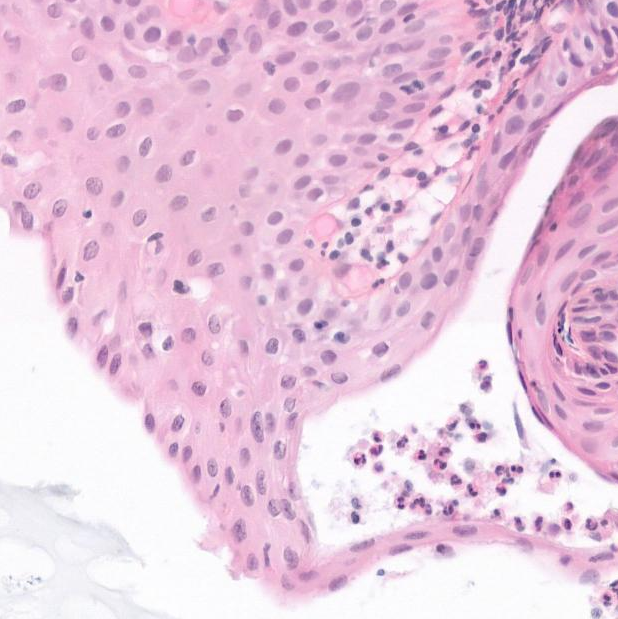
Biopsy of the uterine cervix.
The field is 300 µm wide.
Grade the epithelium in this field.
Low-grade squamous intraepithelial lesion.